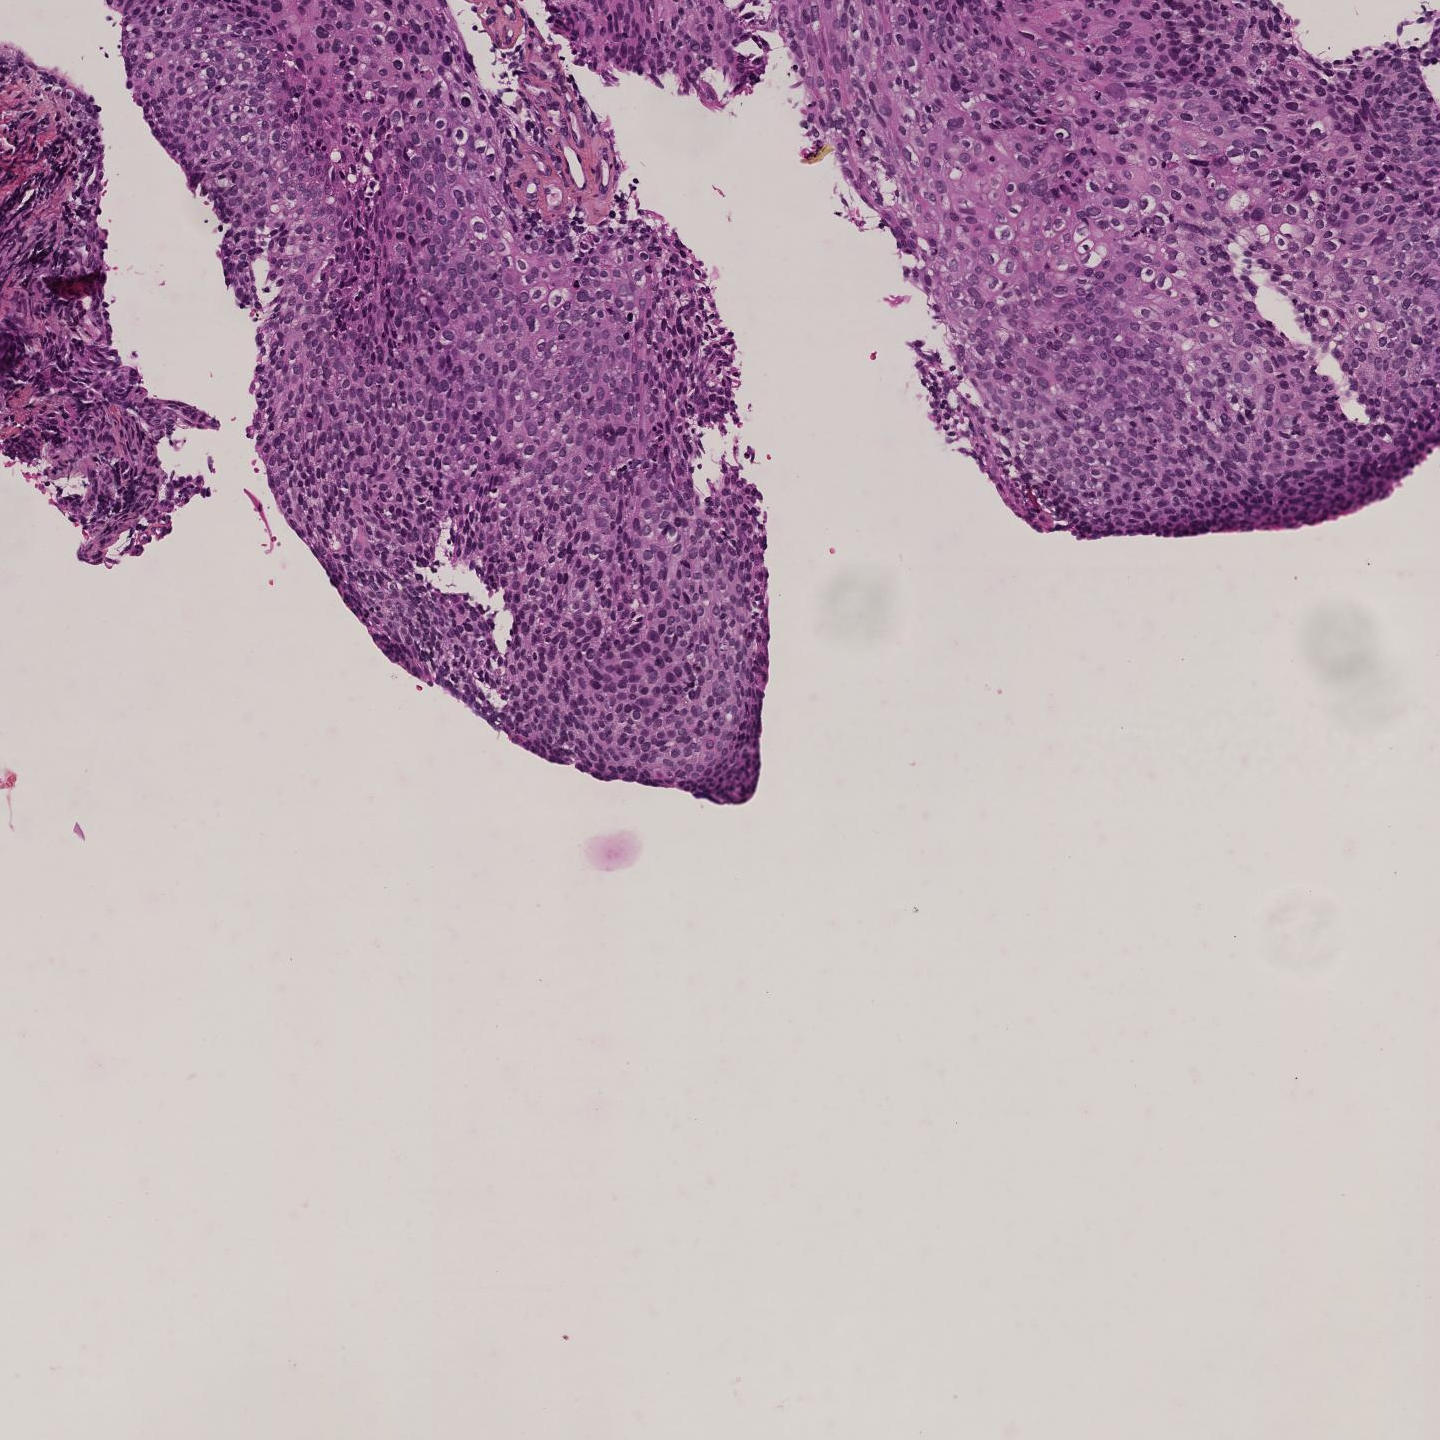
Cervical biopsy.
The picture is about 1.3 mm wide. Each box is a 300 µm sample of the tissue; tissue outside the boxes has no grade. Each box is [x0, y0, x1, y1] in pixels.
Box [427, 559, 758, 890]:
HSIL (high-grade squamous intraepithelial lesion).
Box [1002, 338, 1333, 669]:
HSIL (high-grade squamous intraepithelial lesion).